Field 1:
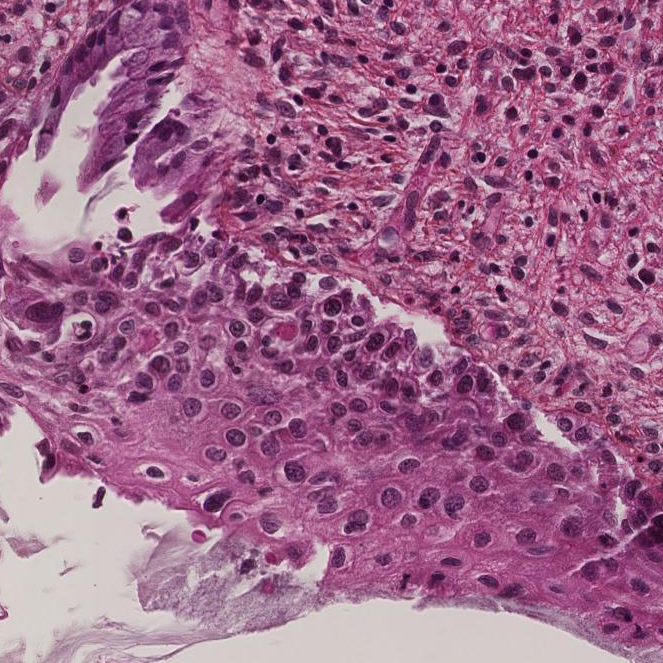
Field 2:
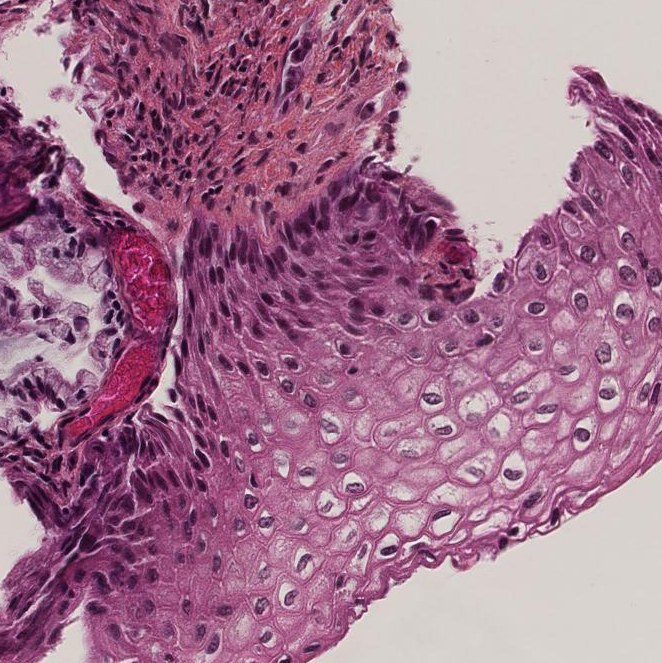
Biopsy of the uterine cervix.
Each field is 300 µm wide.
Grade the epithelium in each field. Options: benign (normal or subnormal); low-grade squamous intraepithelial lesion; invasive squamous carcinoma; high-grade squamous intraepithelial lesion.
Field 1: low-grade squamous intraepithelial lesion.
Field 2: benign (normal or subnormal).